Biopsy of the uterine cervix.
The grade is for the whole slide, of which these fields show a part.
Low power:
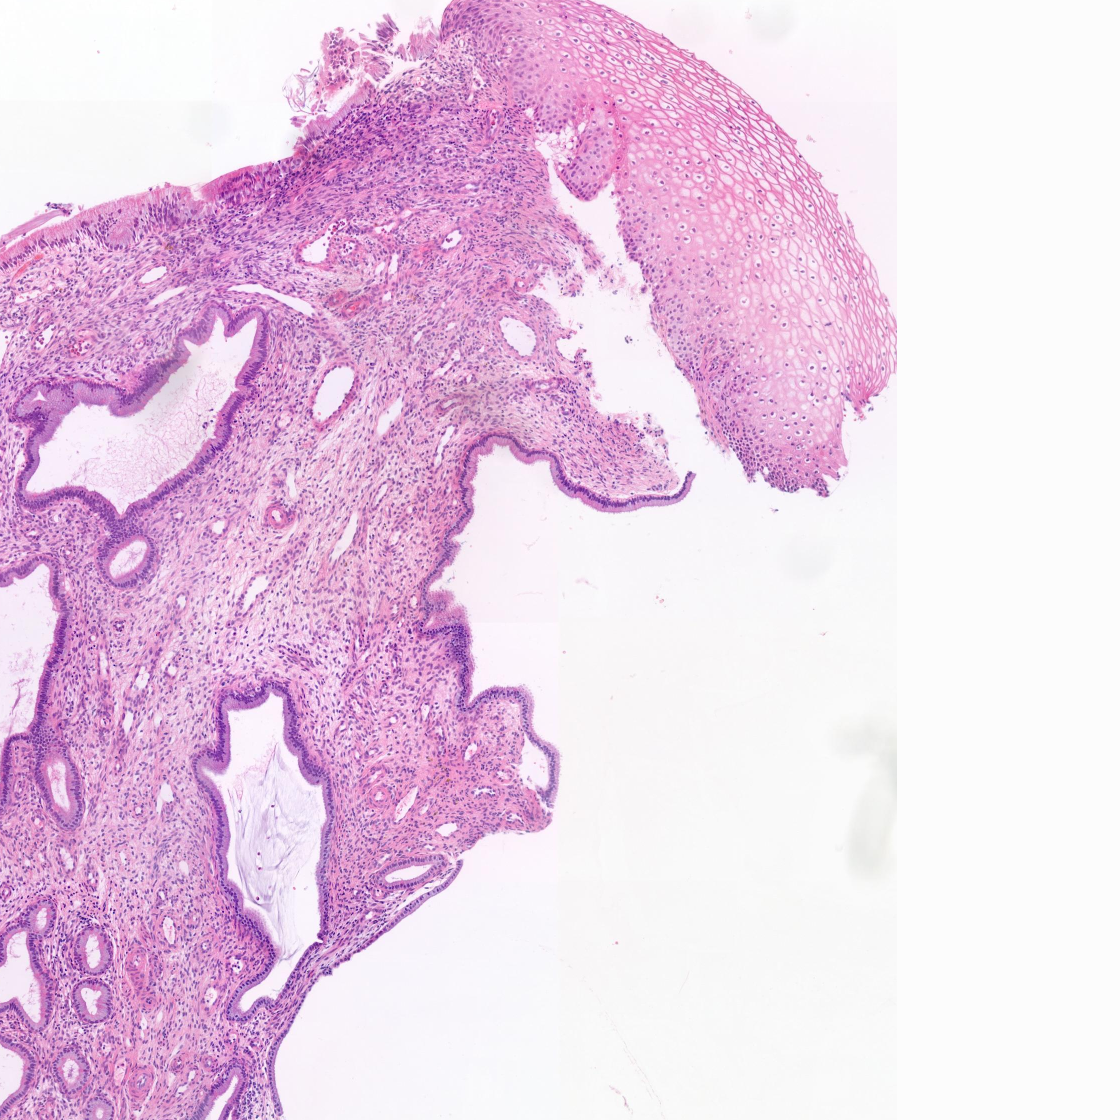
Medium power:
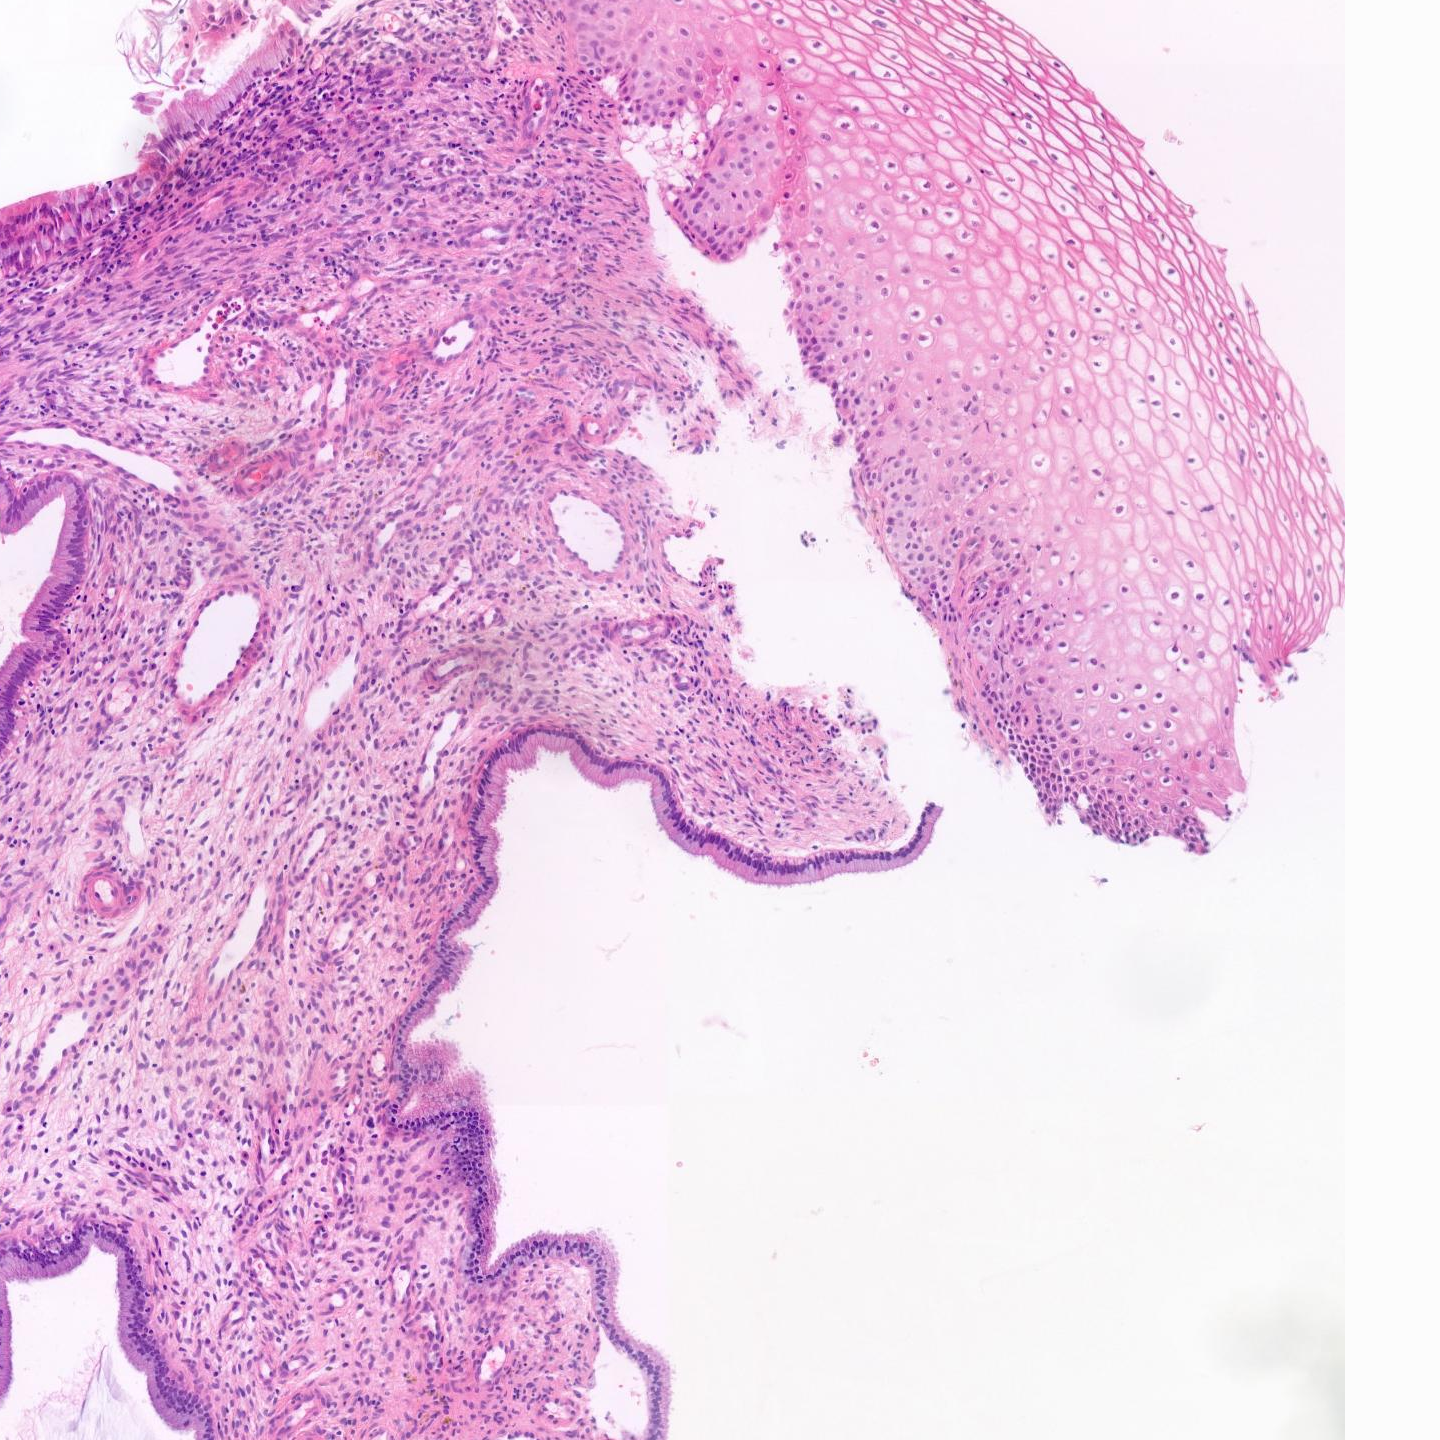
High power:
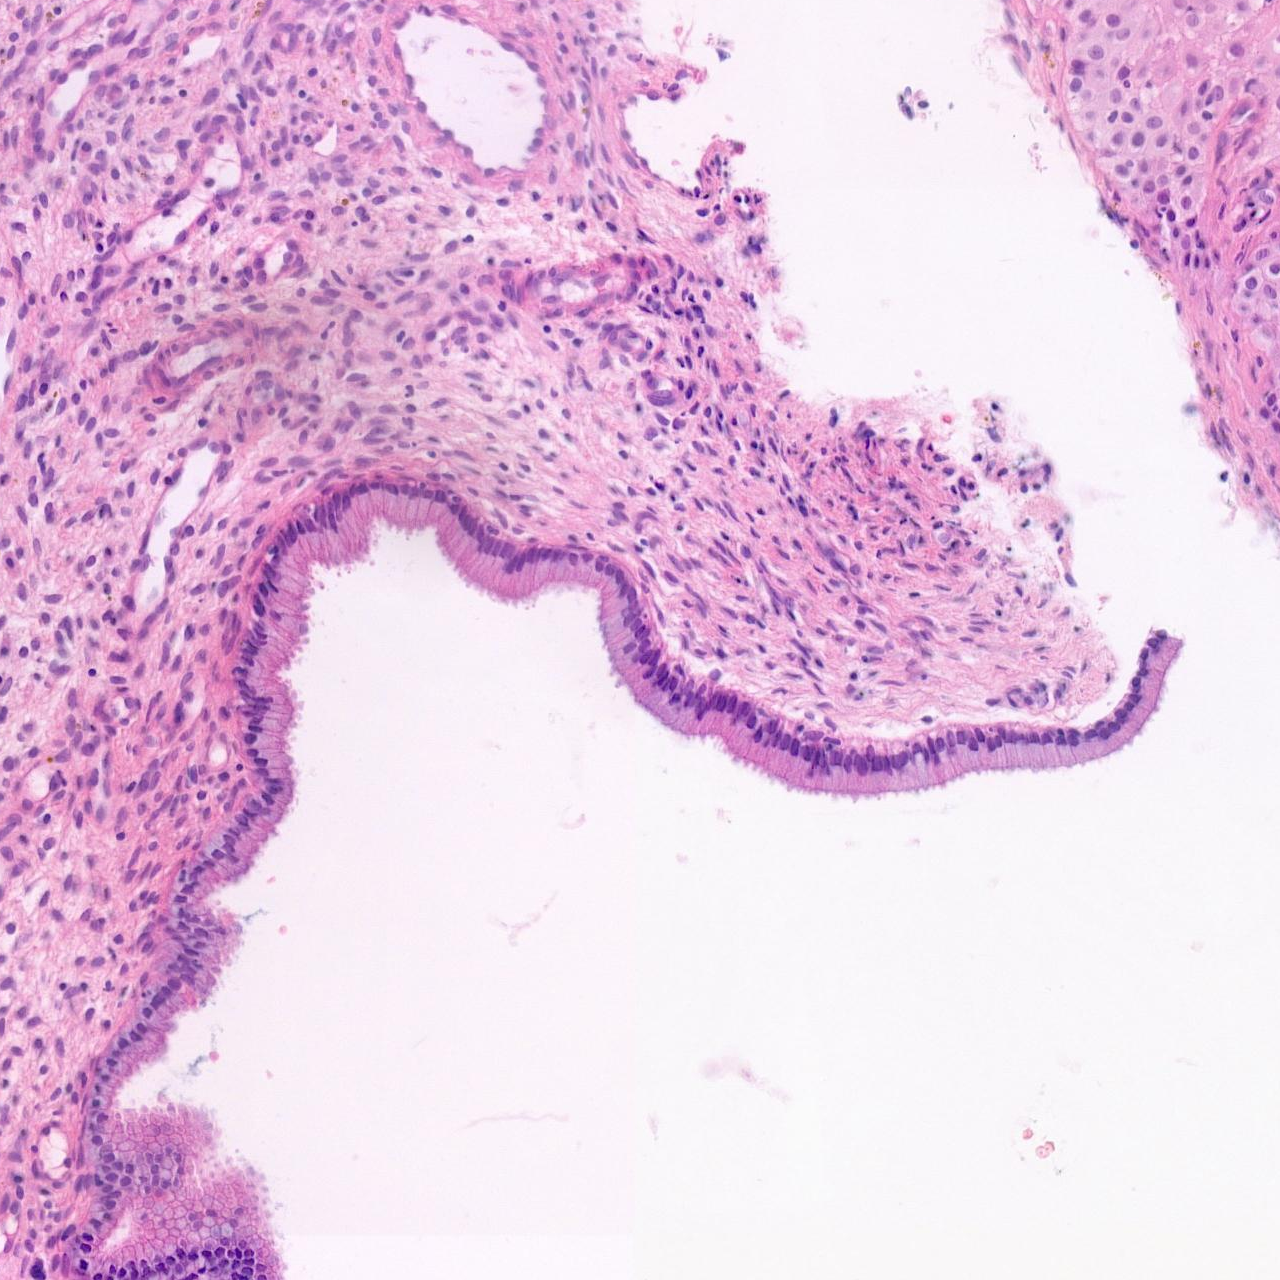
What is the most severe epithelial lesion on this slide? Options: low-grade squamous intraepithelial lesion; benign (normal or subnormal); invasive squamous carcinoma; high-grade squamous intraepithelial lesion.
Benign (normal or subnormal).